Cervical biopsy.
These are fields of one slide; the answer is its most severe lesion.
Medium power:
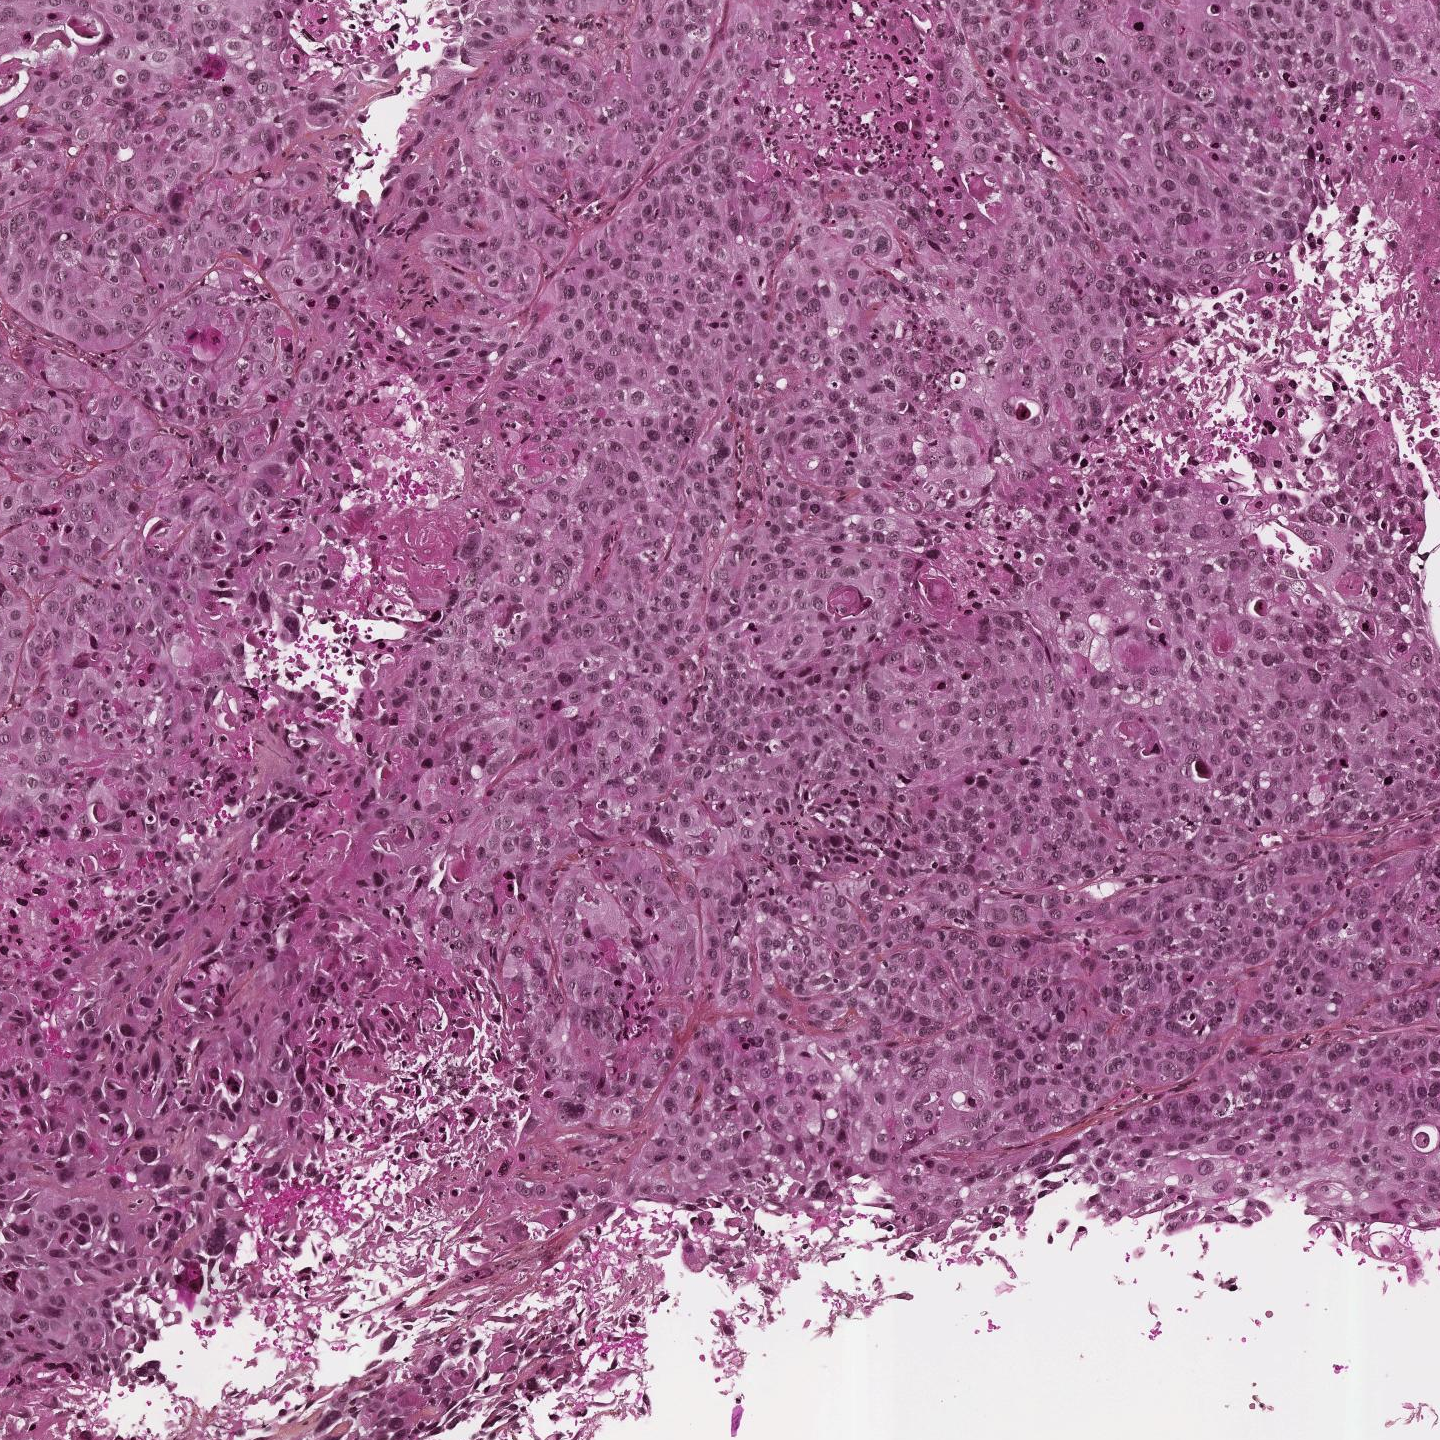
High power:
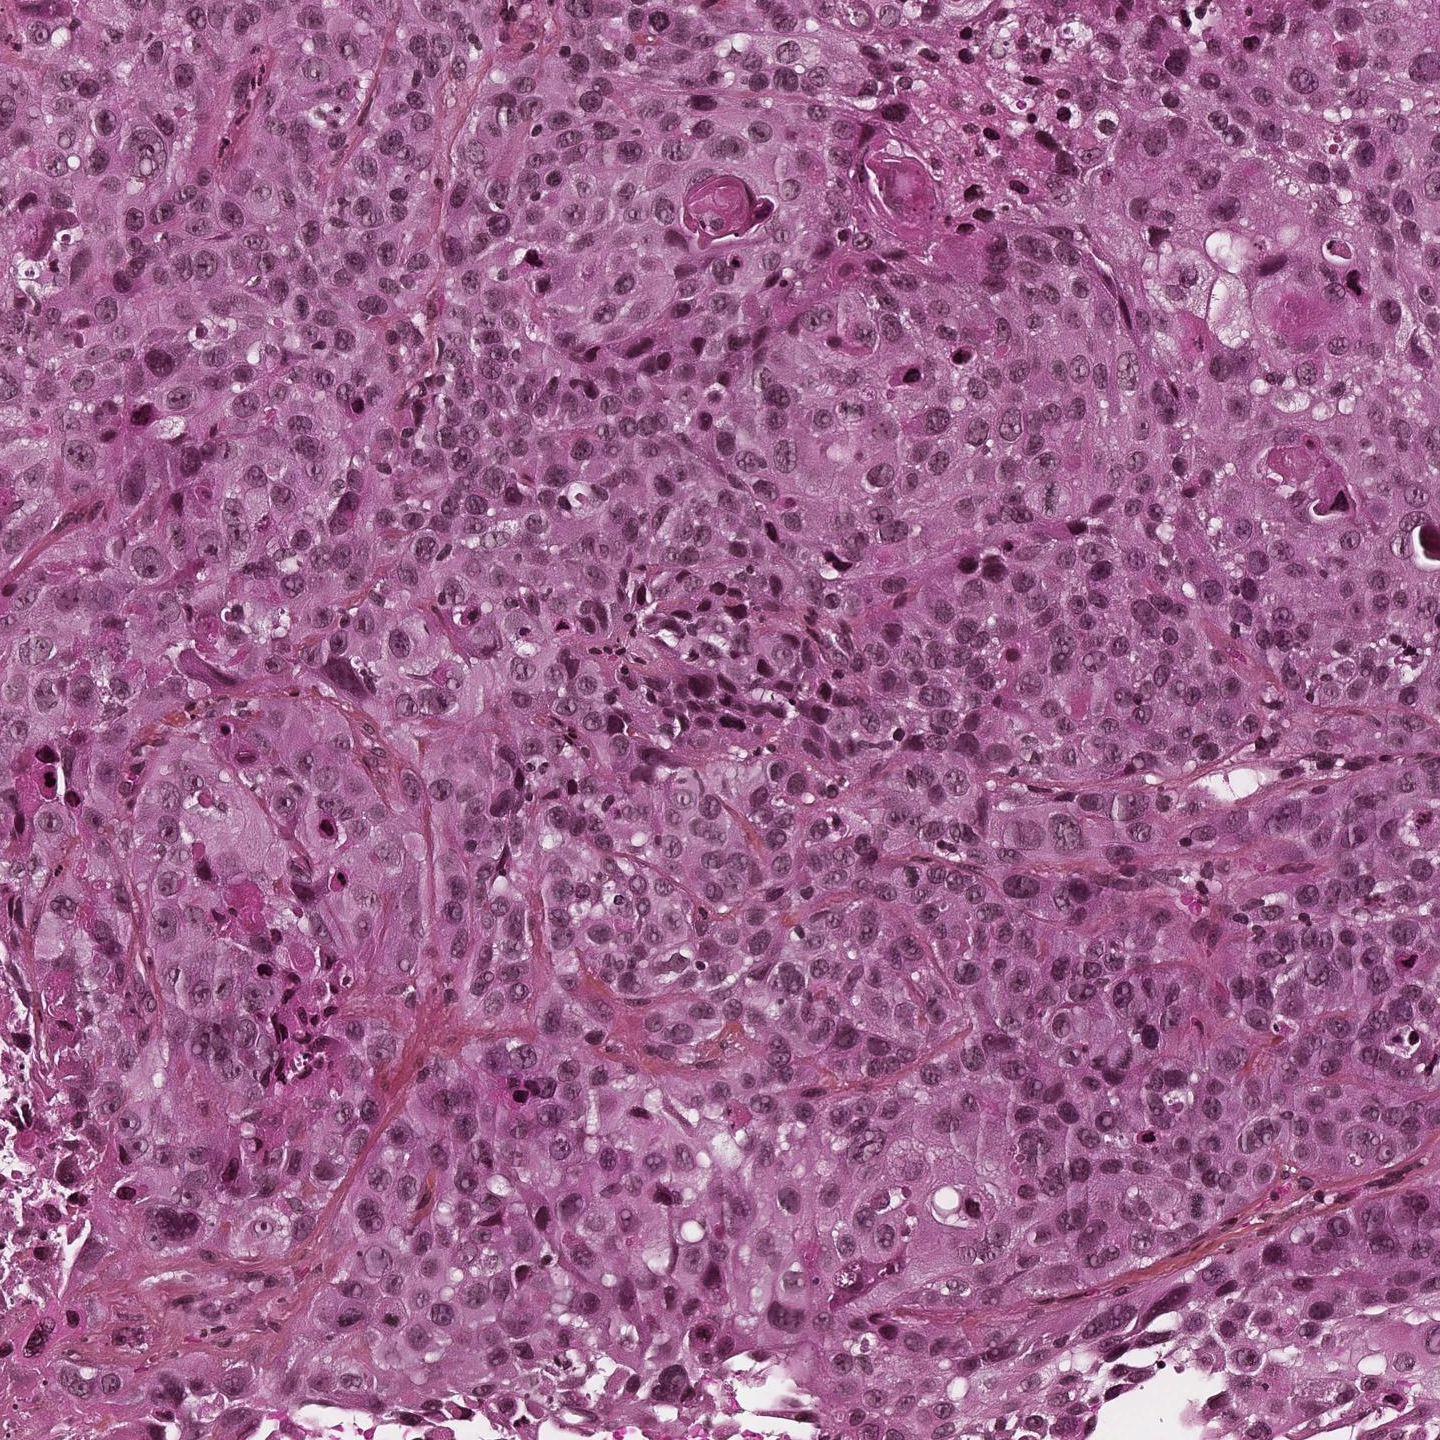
Slide grade: invasive cancer (squamous carcinoma).